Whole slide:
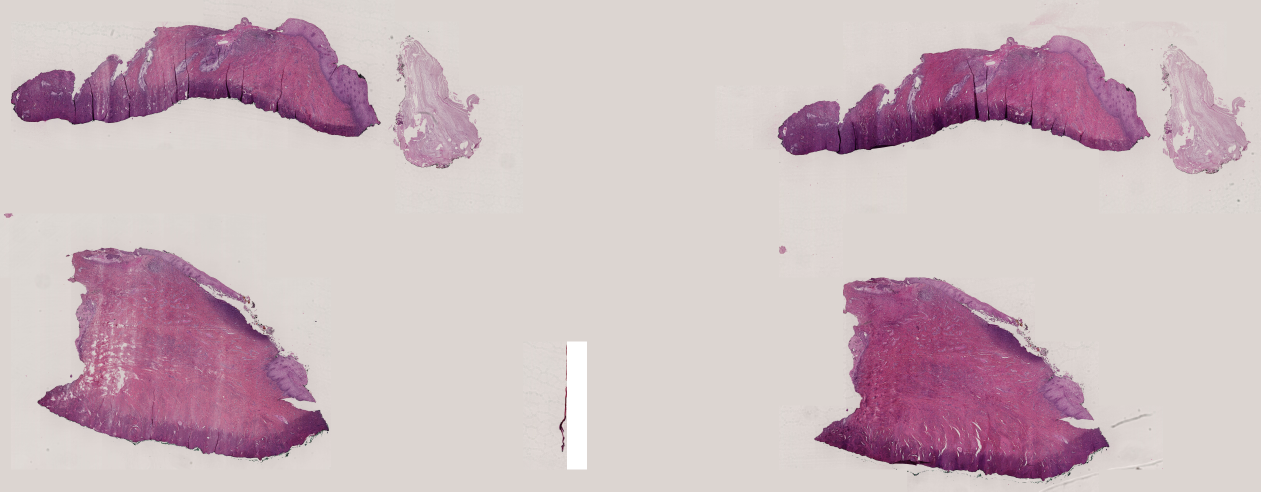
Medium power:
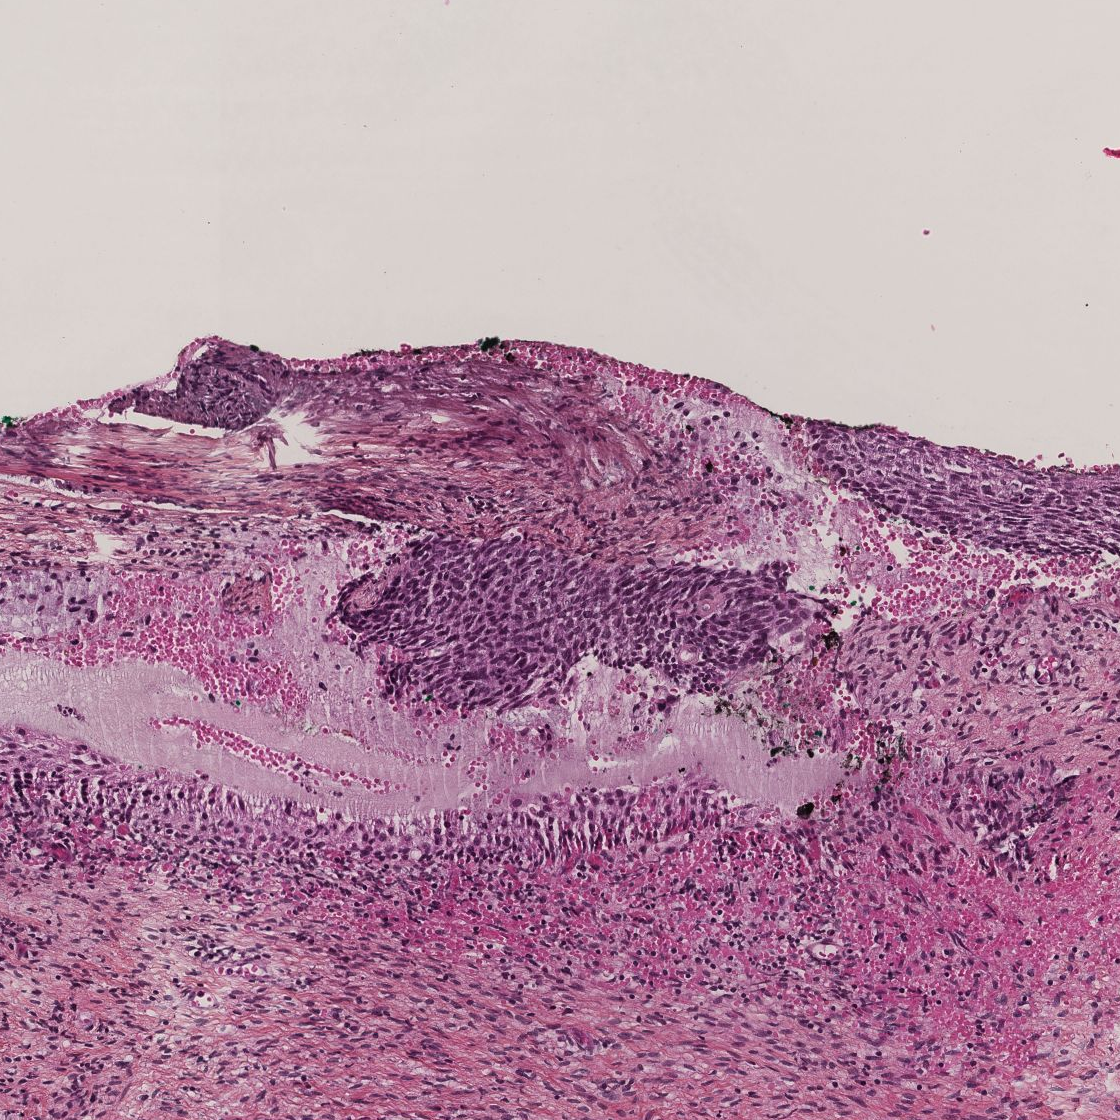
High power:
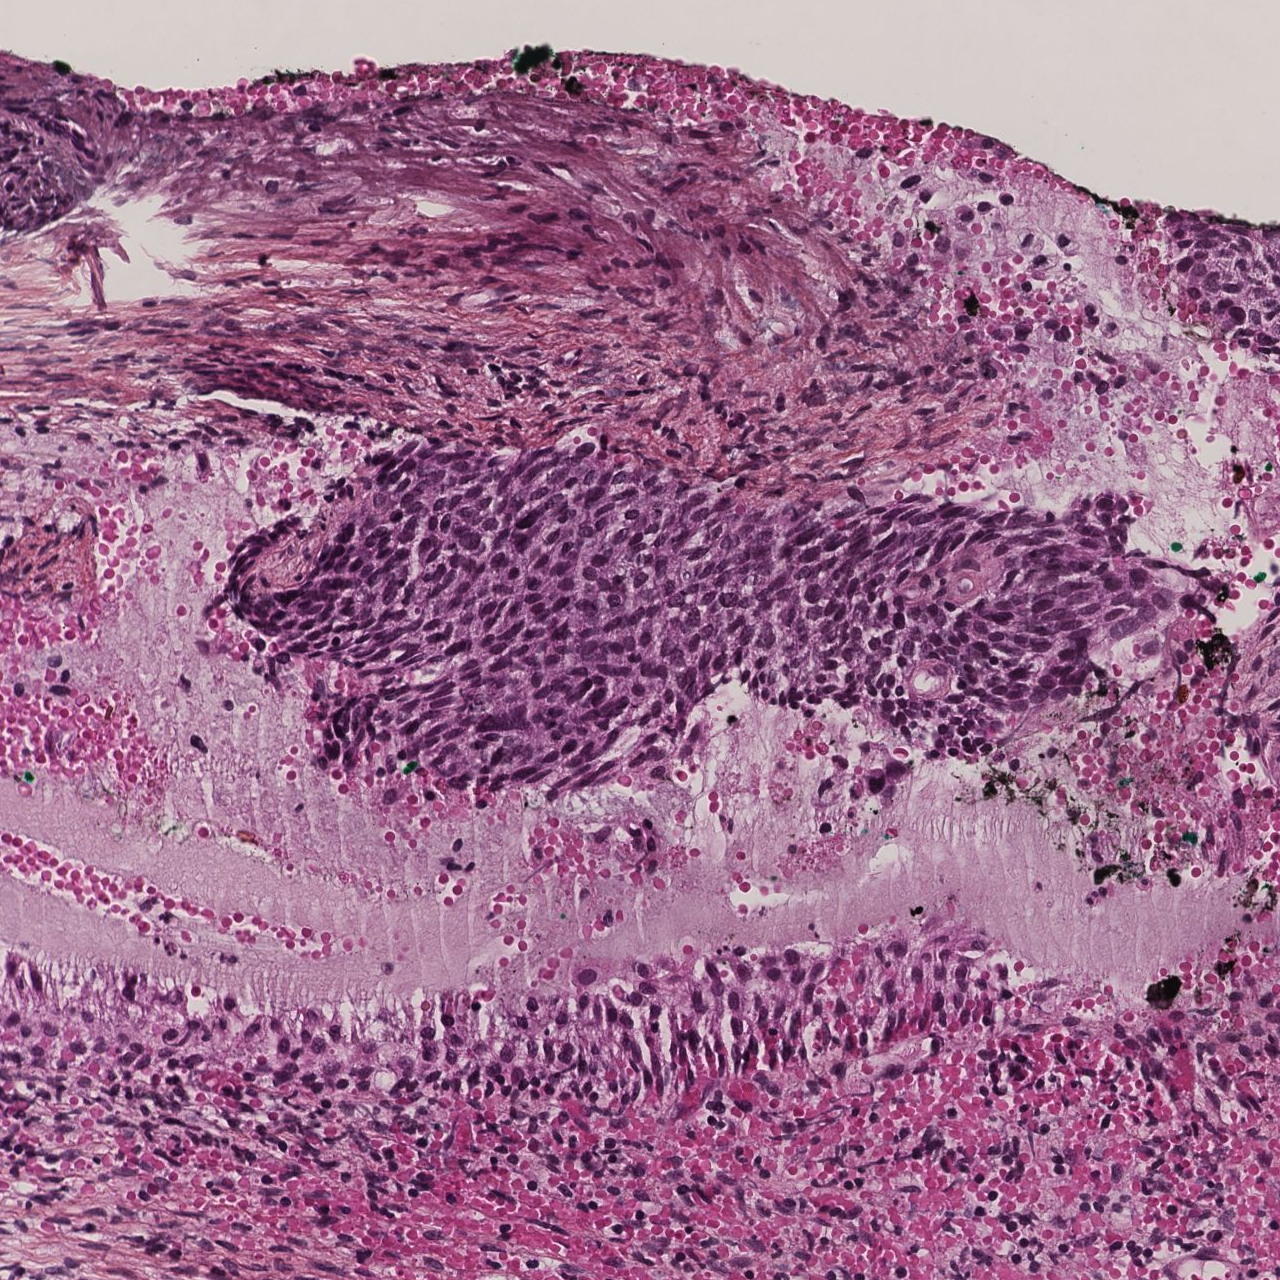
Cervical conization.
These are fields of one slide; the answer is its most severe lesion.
Most severe finding on the slide: high-grade squamous intraepithelial lesion.